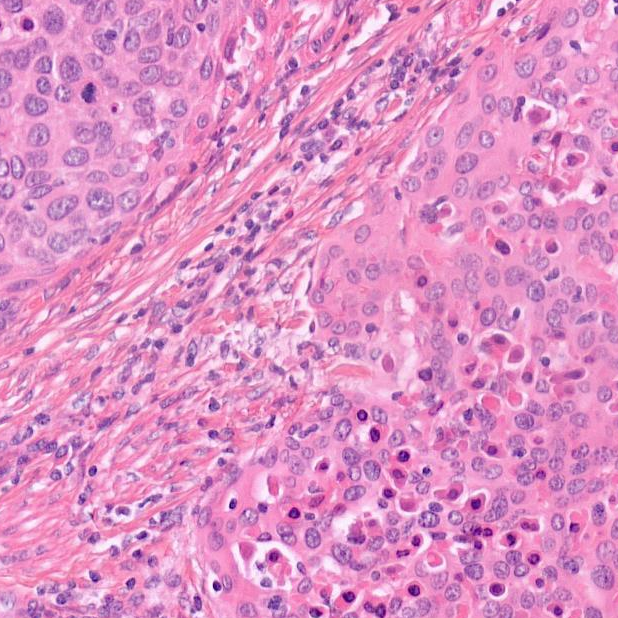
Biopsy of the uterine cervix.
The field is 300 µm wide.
Invasive cancer (squamous carcinoma).